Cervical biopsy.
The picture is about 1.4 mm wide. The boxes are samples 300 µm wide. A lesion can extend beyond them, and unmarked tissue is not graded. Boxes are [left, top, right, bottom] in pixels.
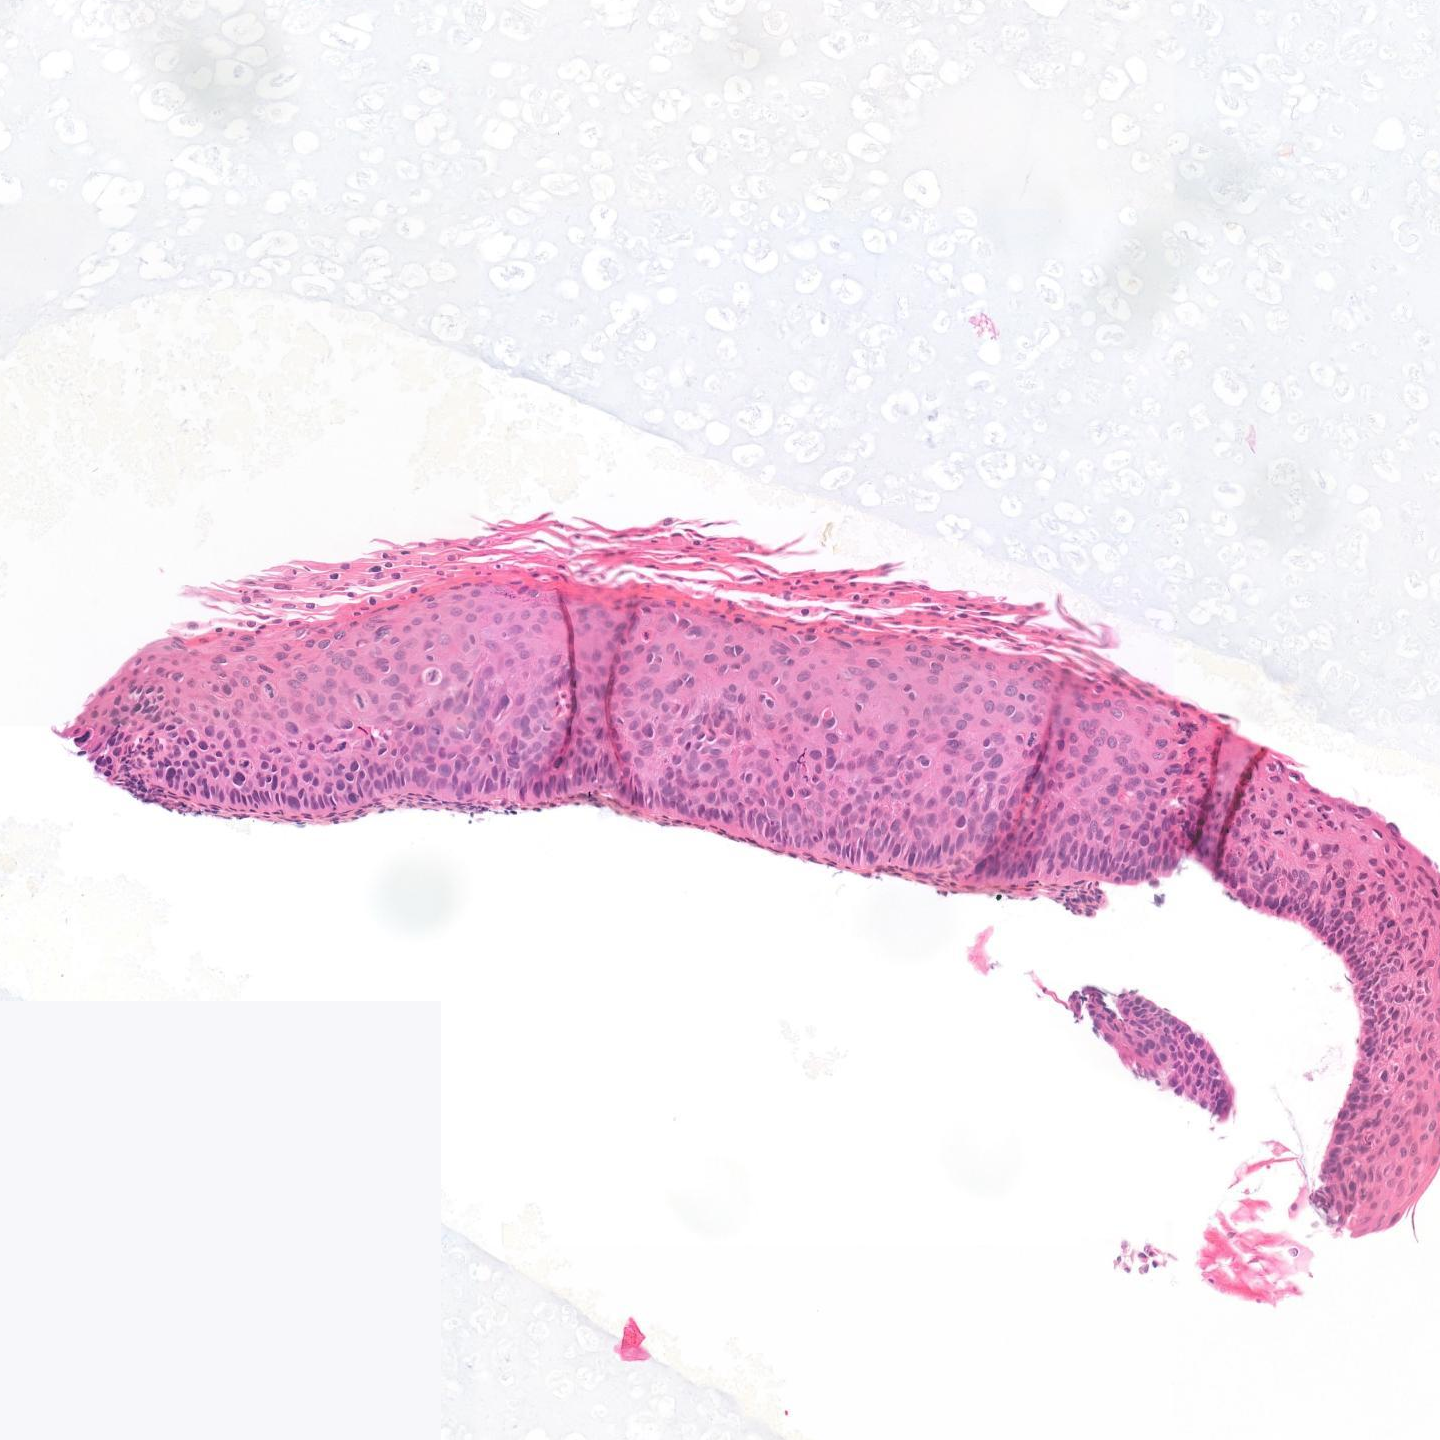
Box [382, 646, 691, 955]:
High-grade squamous intraepithelial lesion.
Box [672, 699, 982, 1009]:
High-grade squamous intraepithelial lesion.
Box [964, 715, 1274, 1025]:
High-grade squamous intraepithelial lesion.
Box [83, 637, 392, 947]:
High-grade squamous intraepithelial lesion.
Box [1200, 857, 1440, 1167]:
High-grade squamous intraepithelial lesion.